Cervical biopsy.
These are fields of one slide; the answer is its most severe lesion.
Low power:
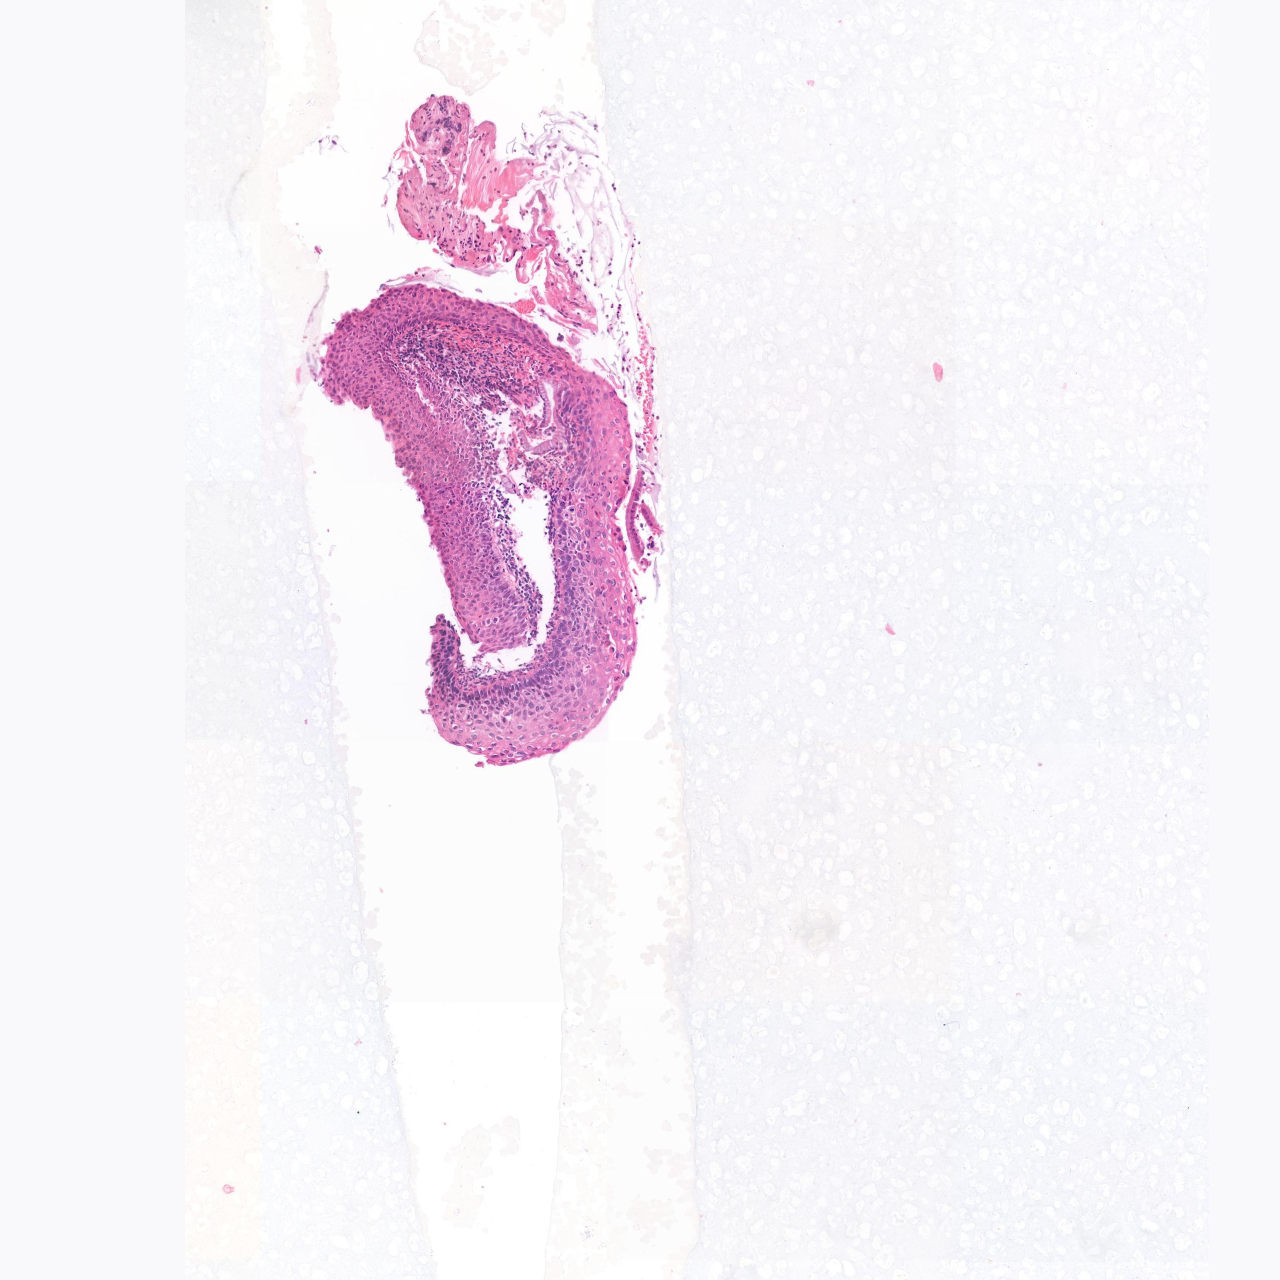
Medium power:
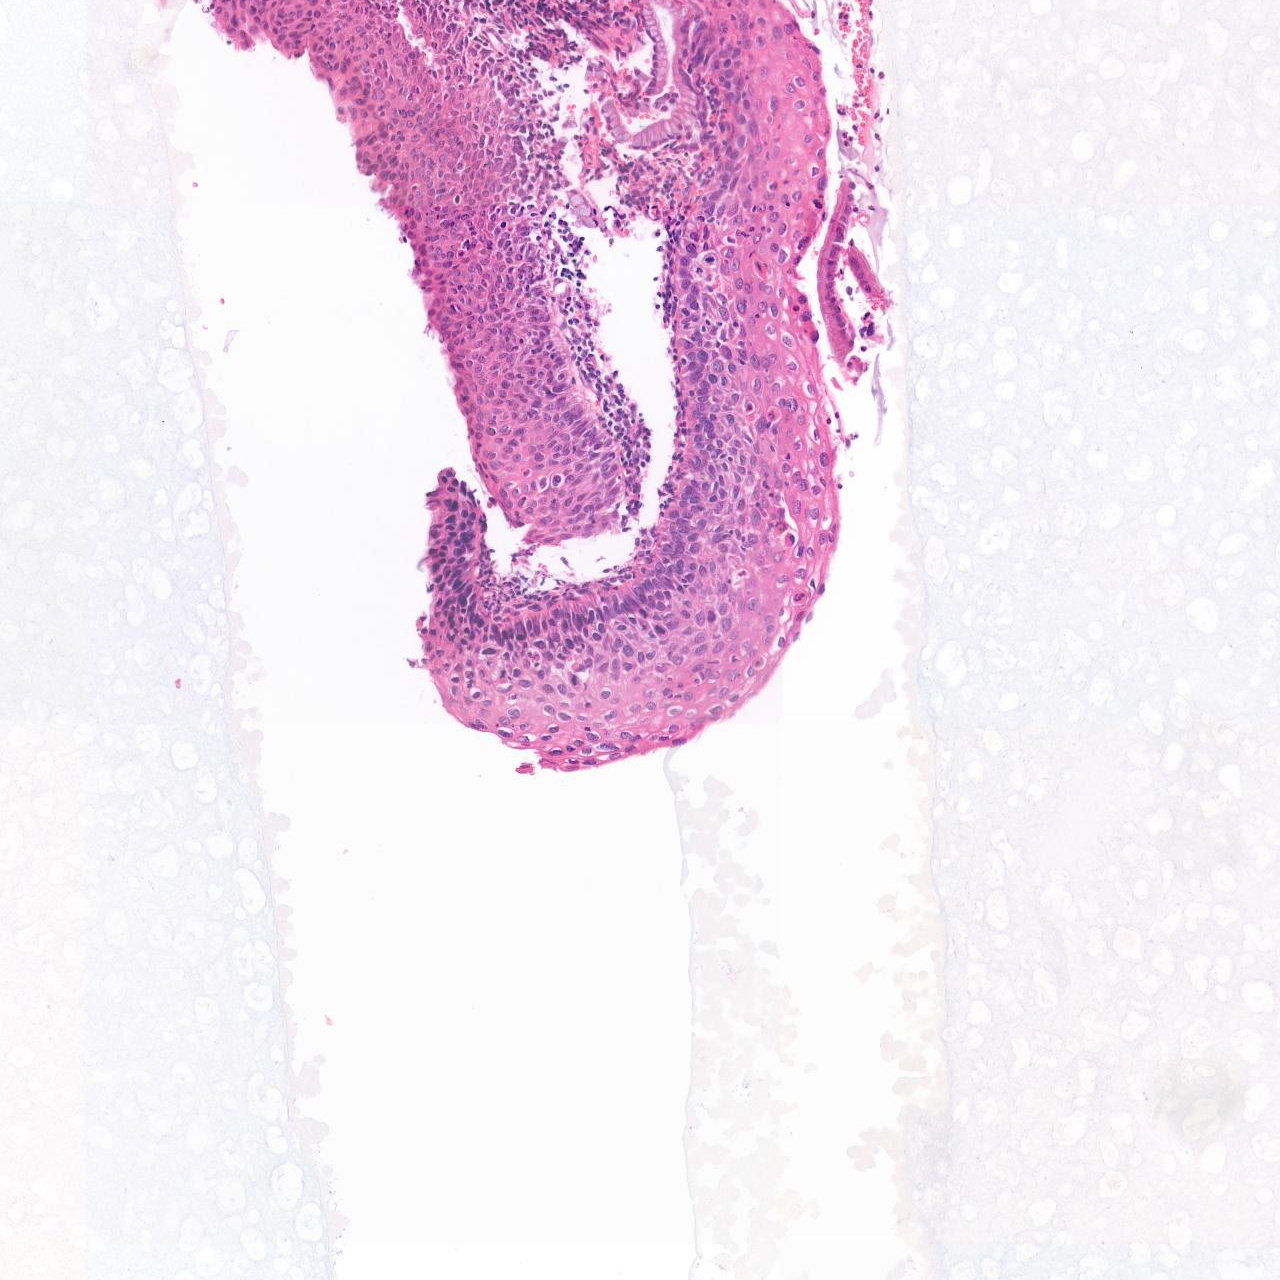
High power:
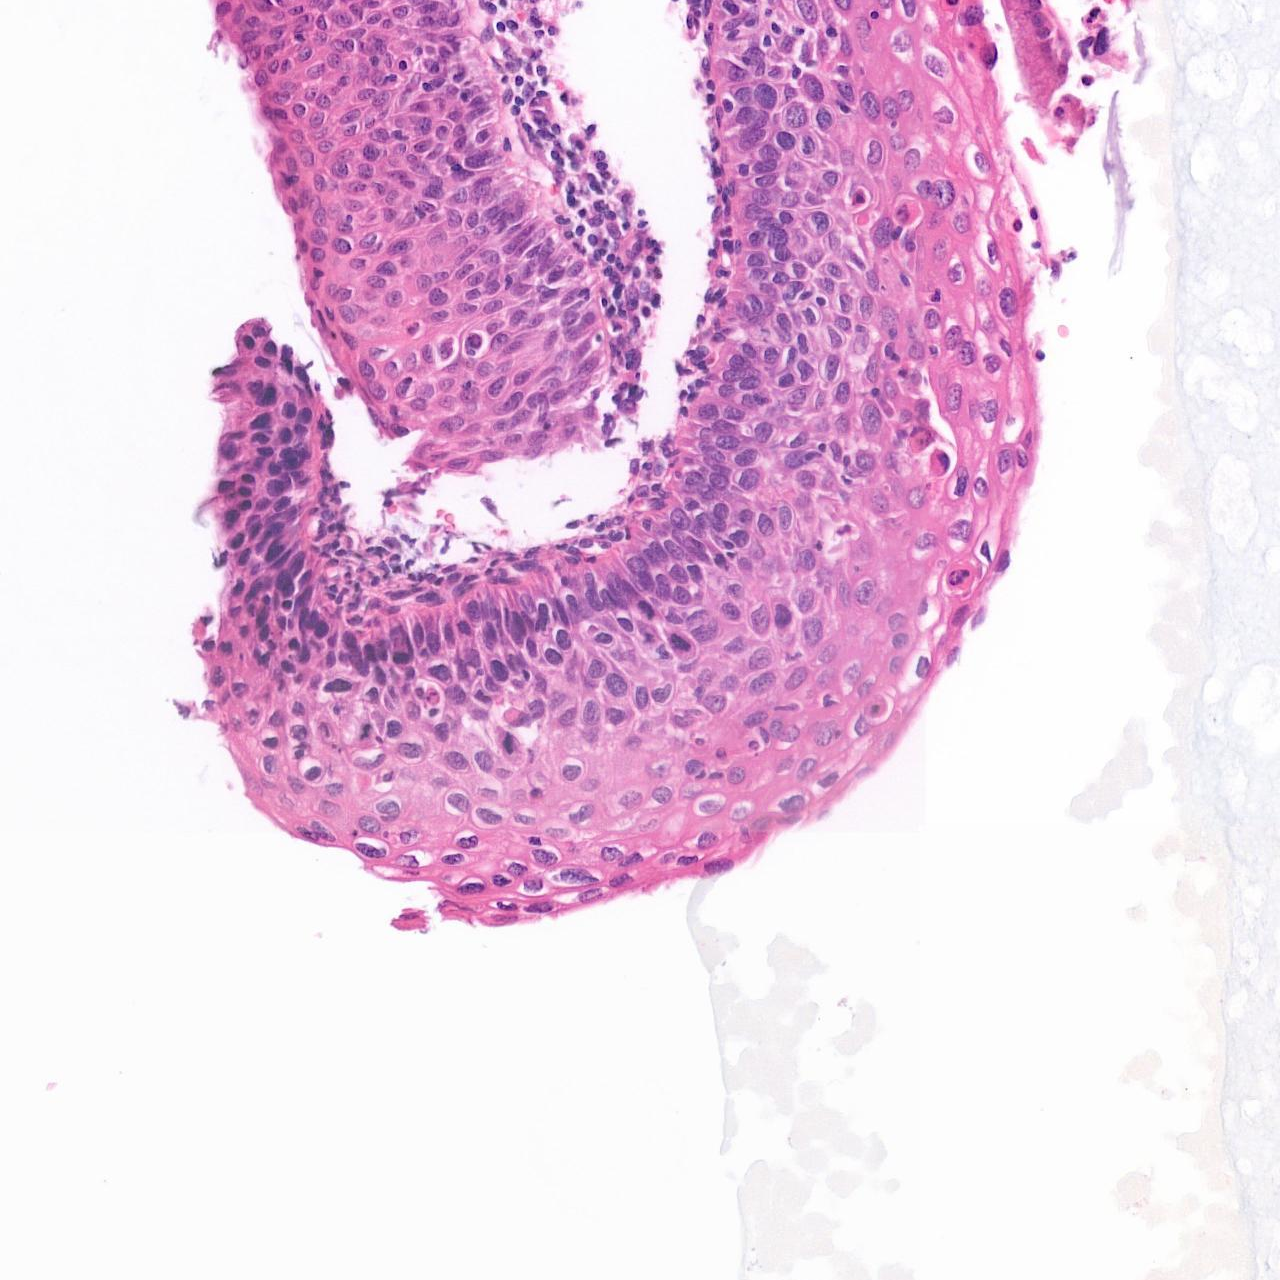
HSIL (high-grade squamous intraepithelial lesion).